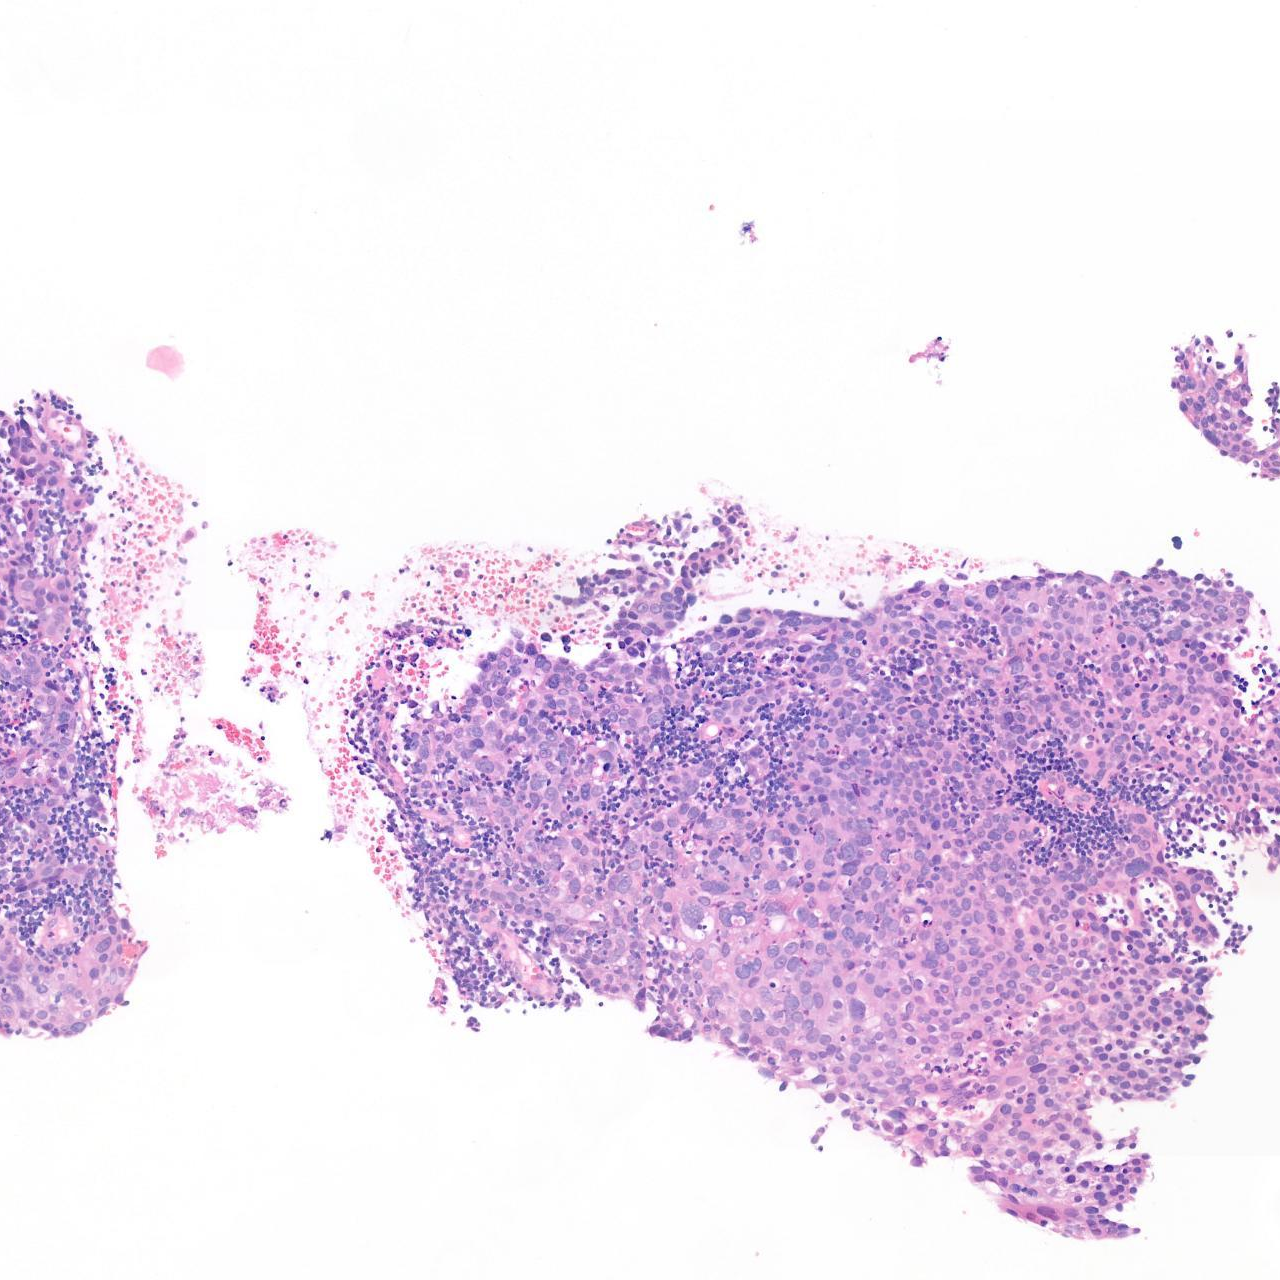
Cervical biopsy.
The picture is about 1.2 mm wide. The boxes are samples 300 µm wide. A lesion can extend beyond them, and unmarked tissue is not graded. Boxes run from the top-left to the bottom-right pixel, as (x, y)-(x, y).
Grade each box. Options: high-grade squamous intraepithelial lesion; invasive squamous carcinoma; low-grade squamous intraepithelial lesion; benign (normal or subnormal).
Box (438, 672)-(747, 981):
Invasive squamous carcinoma.
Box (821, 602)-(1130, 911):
Invasive squamous carcinoma.